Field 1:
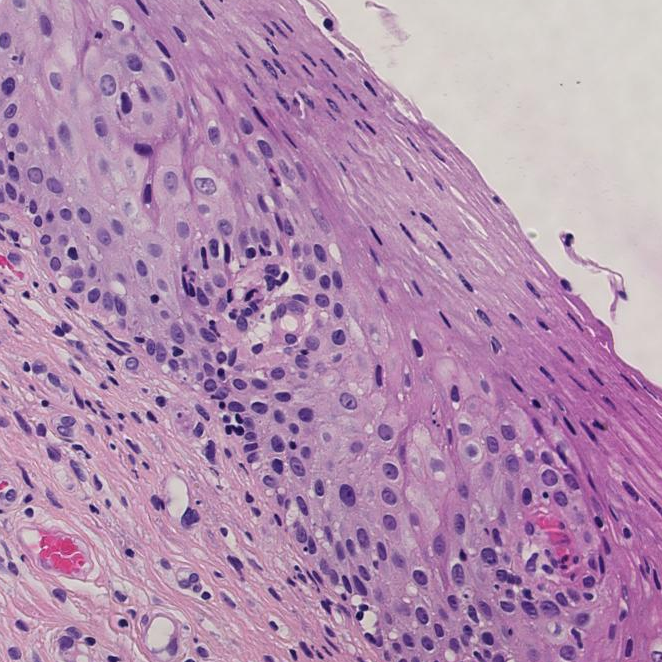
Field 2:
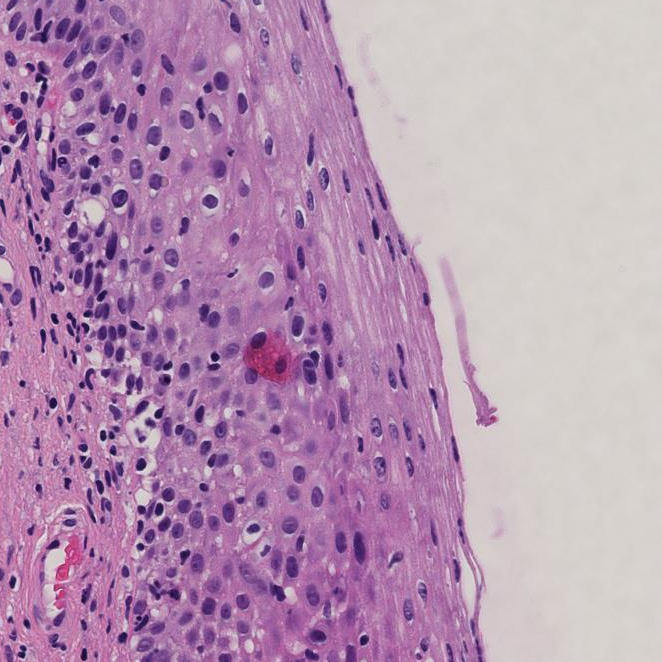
Cervical biopsy.
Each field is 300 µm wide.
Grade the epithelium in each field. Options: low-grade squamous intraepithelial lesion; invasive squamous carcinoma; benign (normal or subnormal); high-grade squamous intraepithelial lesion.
Field 1: benign (normal or subnormal).
Field 2: benign (normal or subnormal).